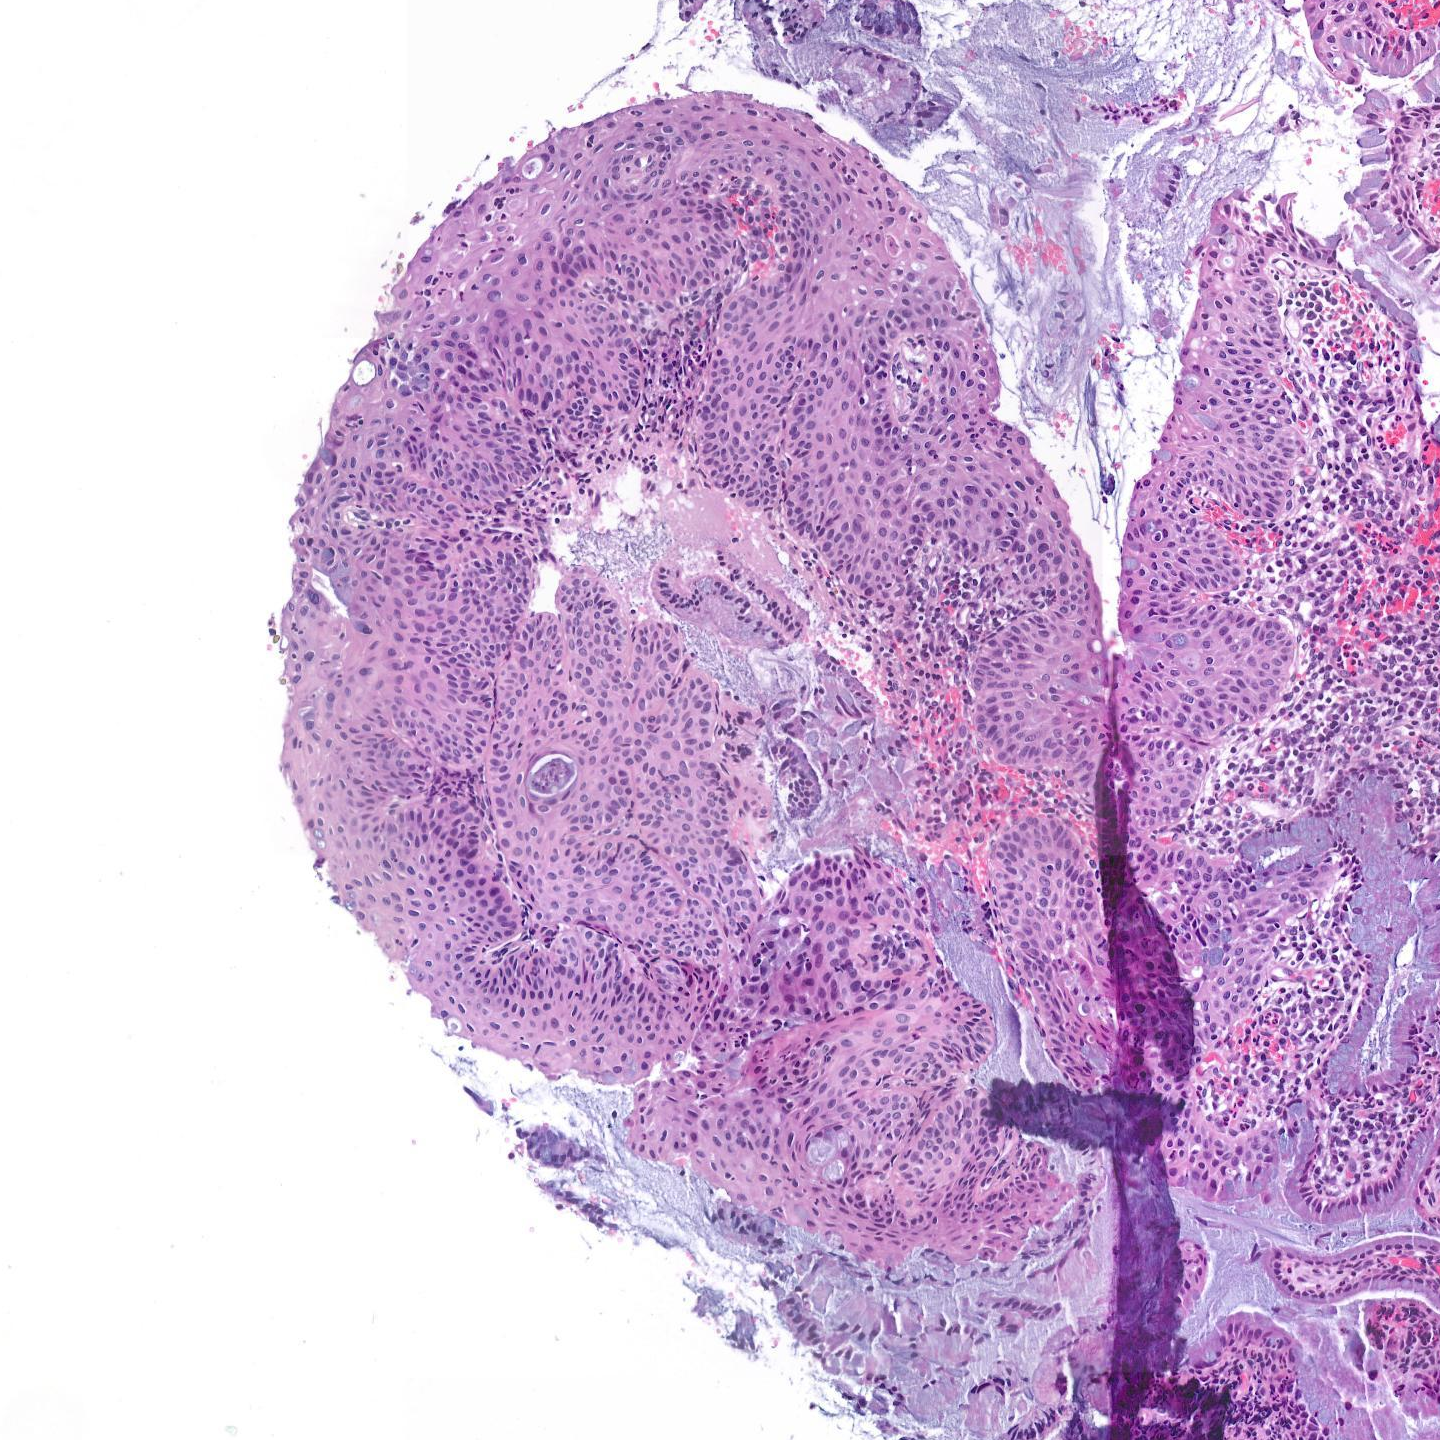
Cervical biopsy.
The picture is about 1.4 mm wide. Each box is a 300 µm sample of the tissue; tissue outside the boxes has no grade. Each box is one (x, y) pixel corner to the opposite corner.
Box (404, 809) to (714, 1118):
Benign.
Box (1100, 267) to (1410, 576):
Benign.